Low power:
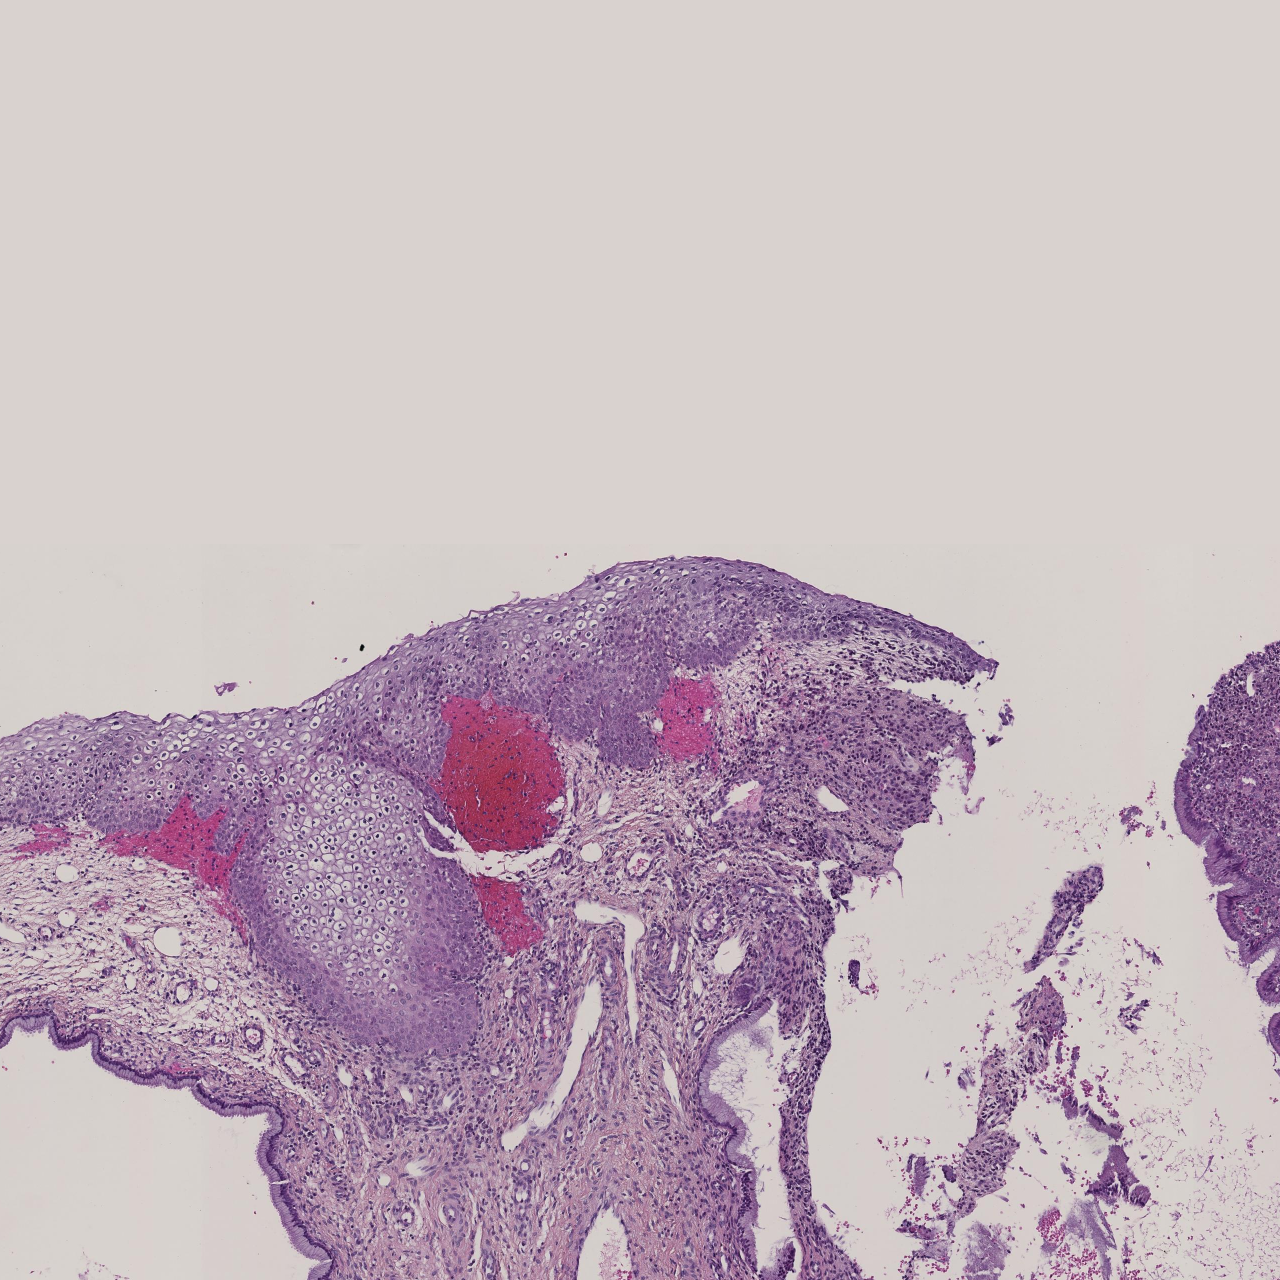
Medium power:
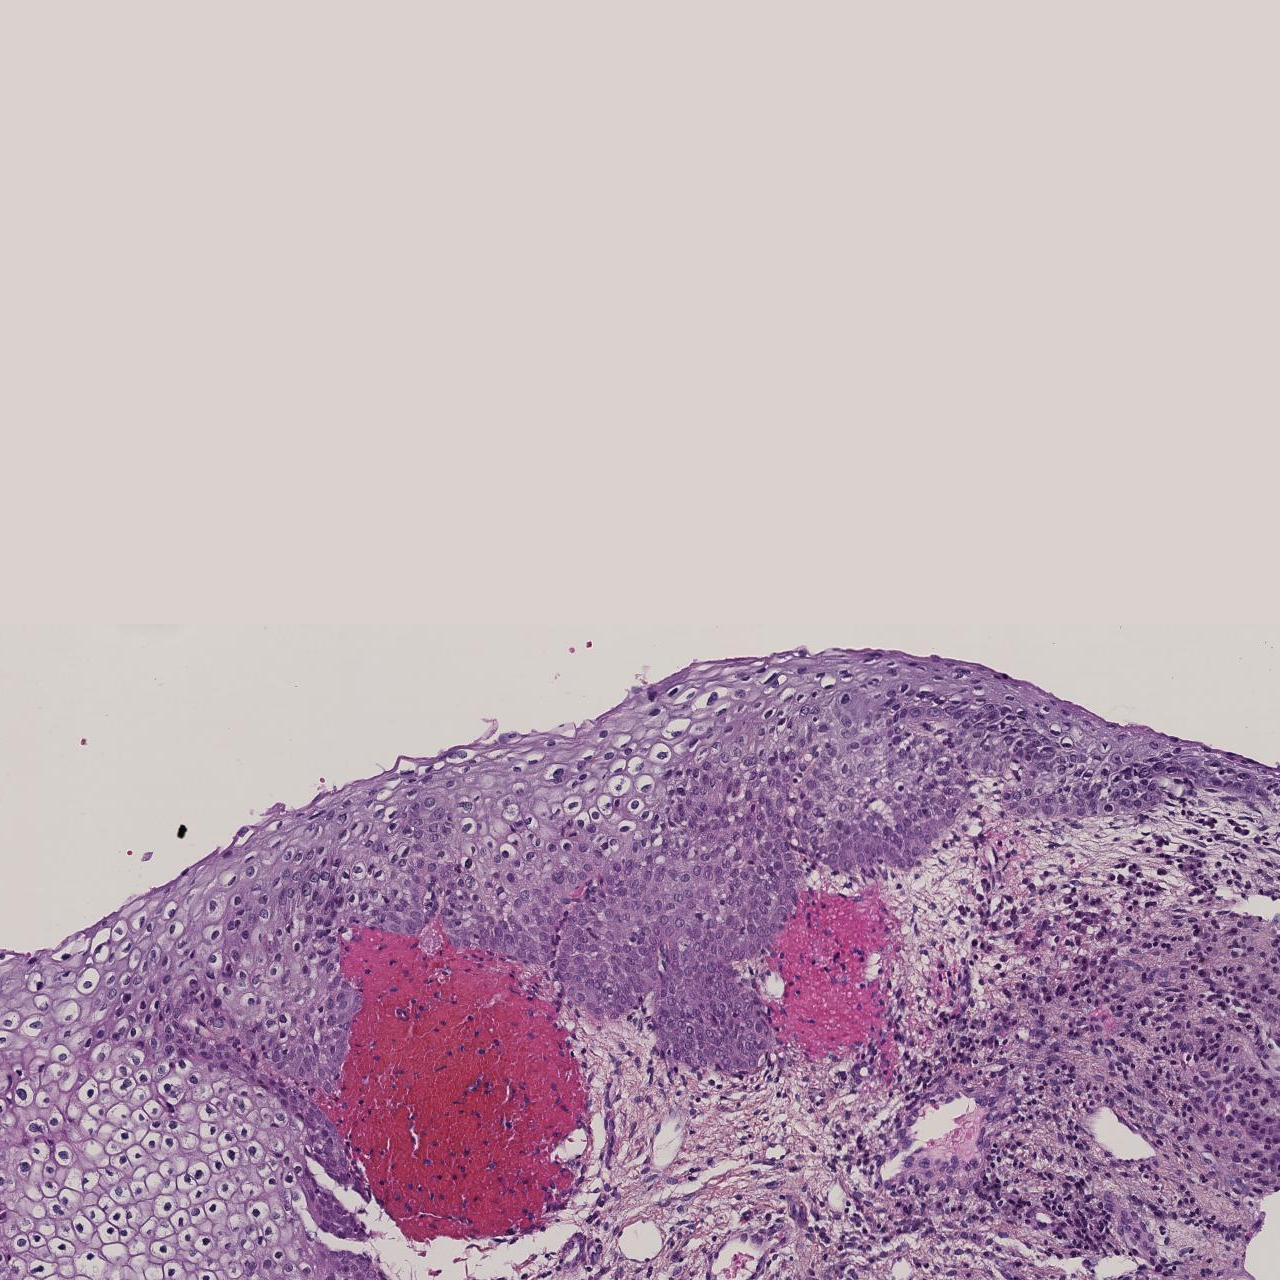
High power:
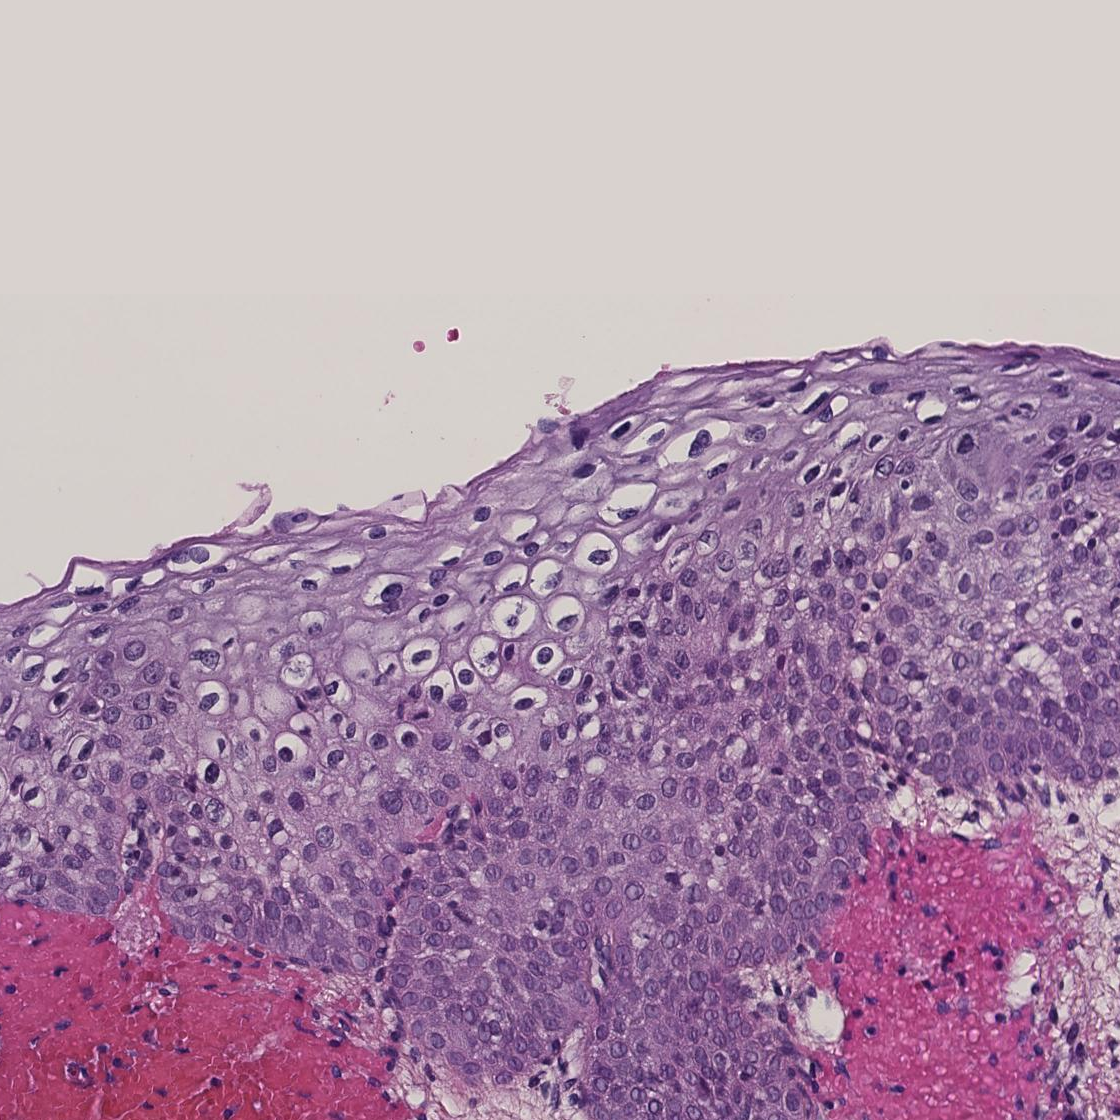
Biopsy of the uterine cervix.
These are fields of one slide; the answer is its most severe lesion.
Low-grade squamous intraepithelial lesion.